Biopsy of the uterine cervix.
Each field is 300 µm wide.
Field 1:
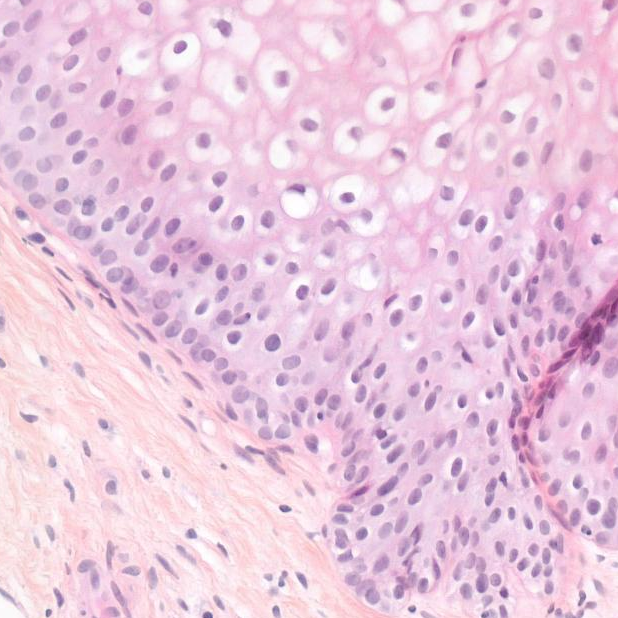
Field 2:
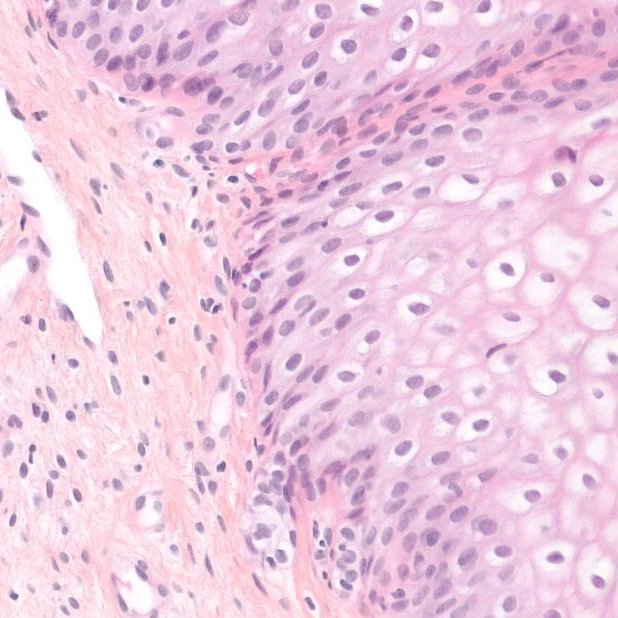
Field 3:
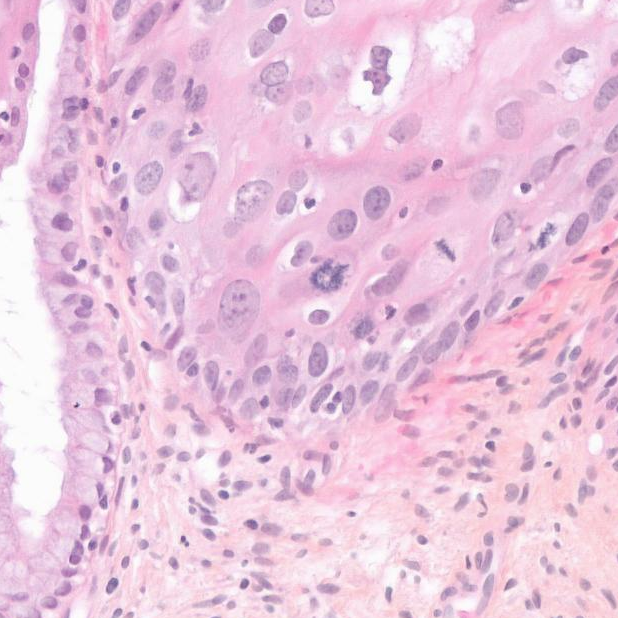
Field 1: benign.
Field 2: benign.
Field 3: LSIL (low-grade squamous intraepithelial lesion).